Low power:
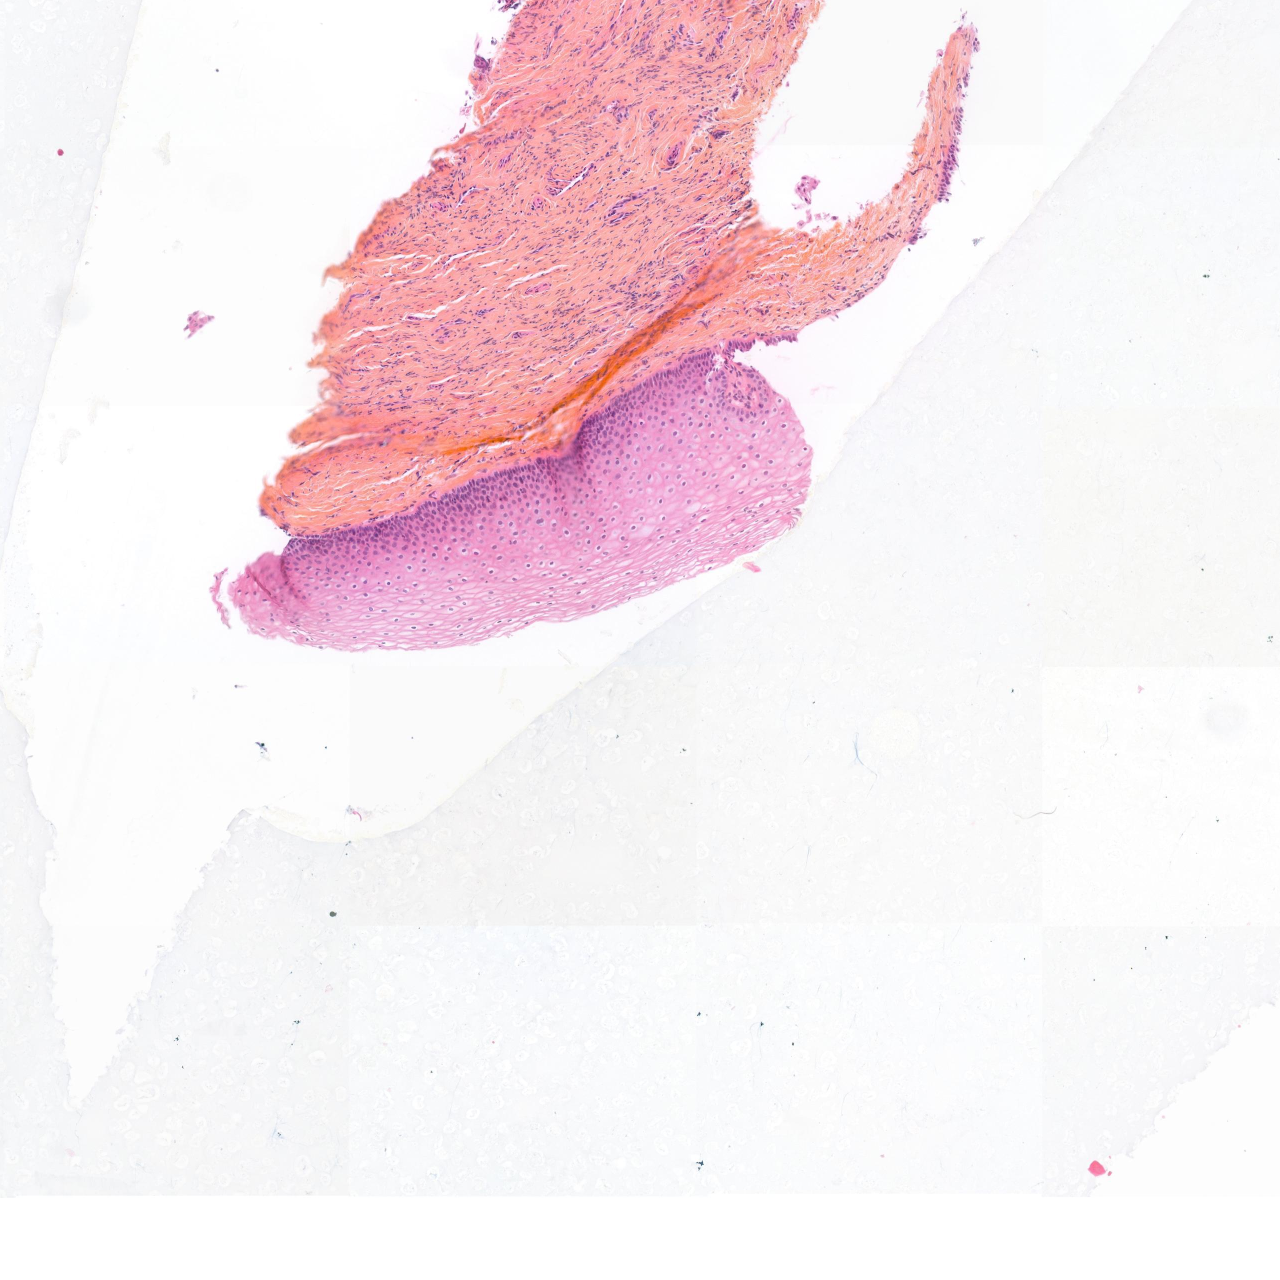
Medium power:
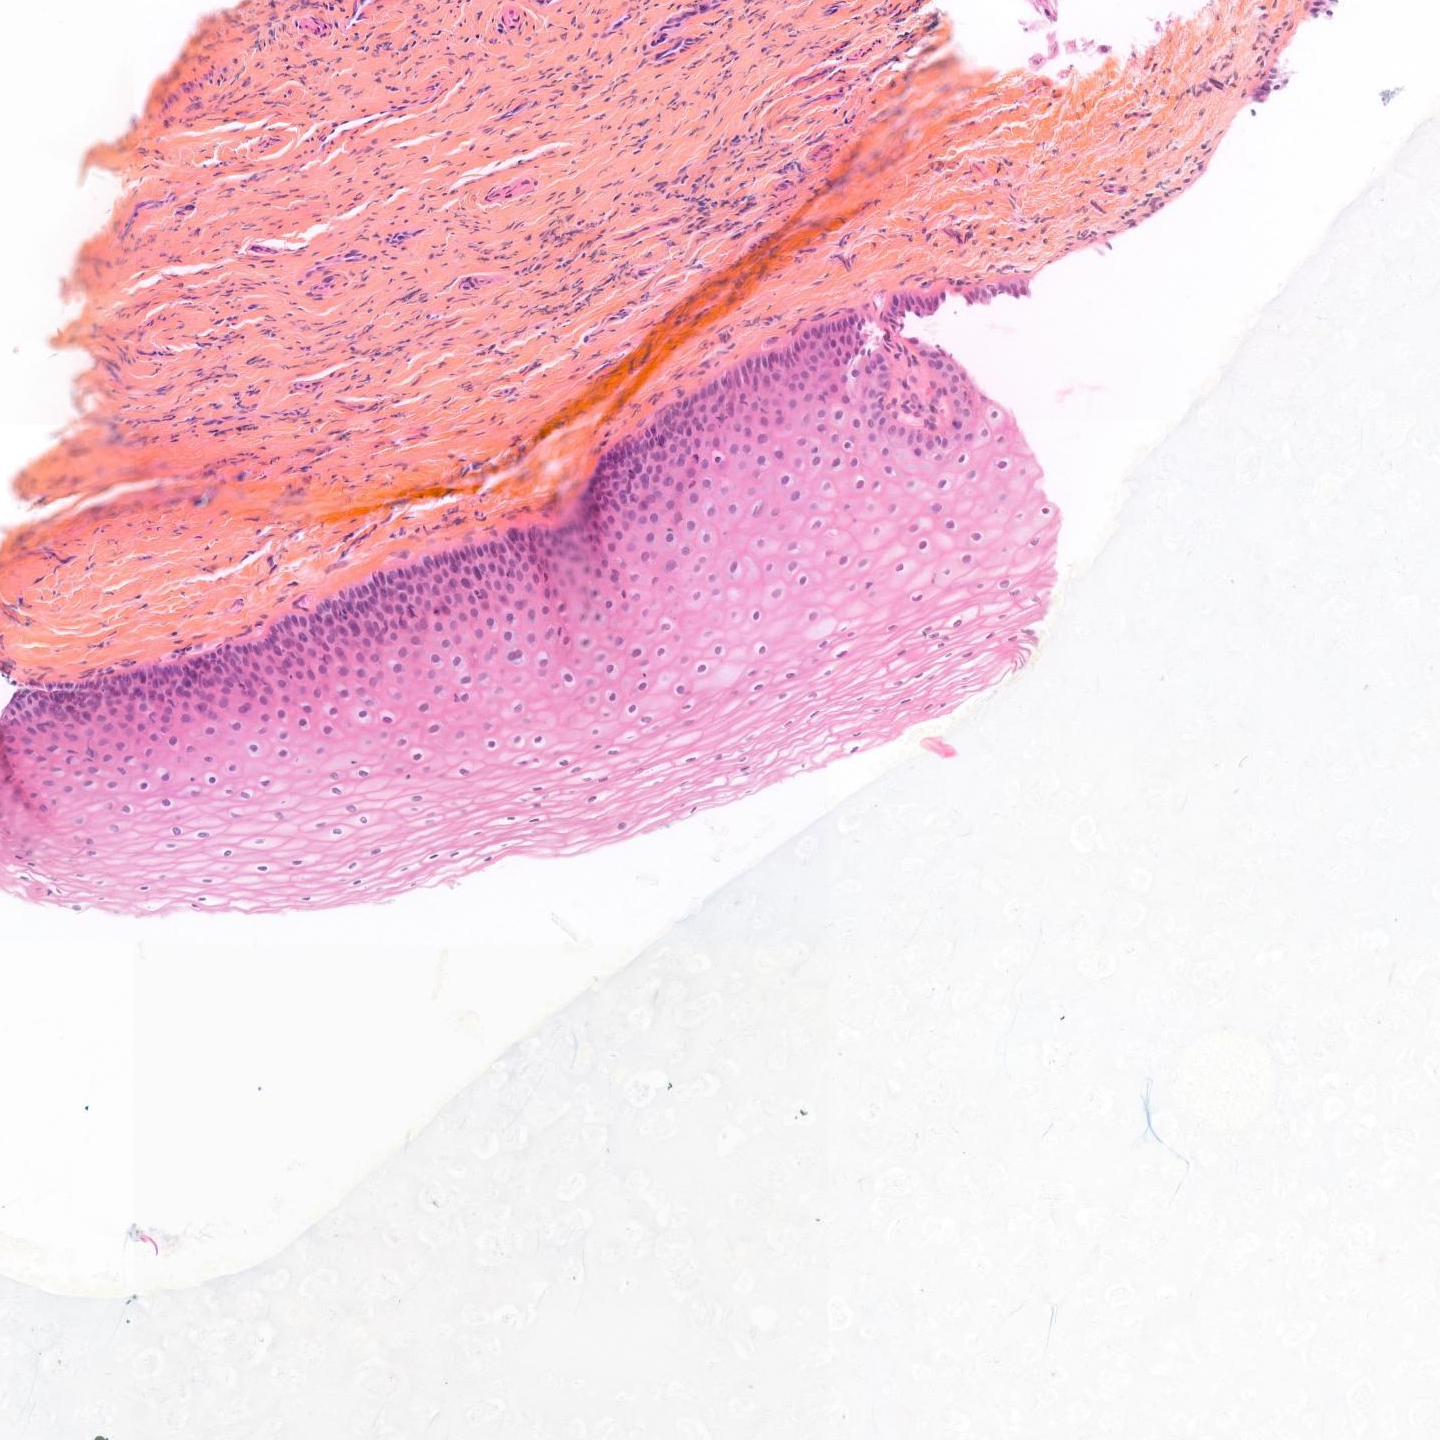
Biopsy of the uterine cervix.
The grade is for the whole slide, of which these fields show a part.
Most severe finding on the slide: benign (normal or subnormal).